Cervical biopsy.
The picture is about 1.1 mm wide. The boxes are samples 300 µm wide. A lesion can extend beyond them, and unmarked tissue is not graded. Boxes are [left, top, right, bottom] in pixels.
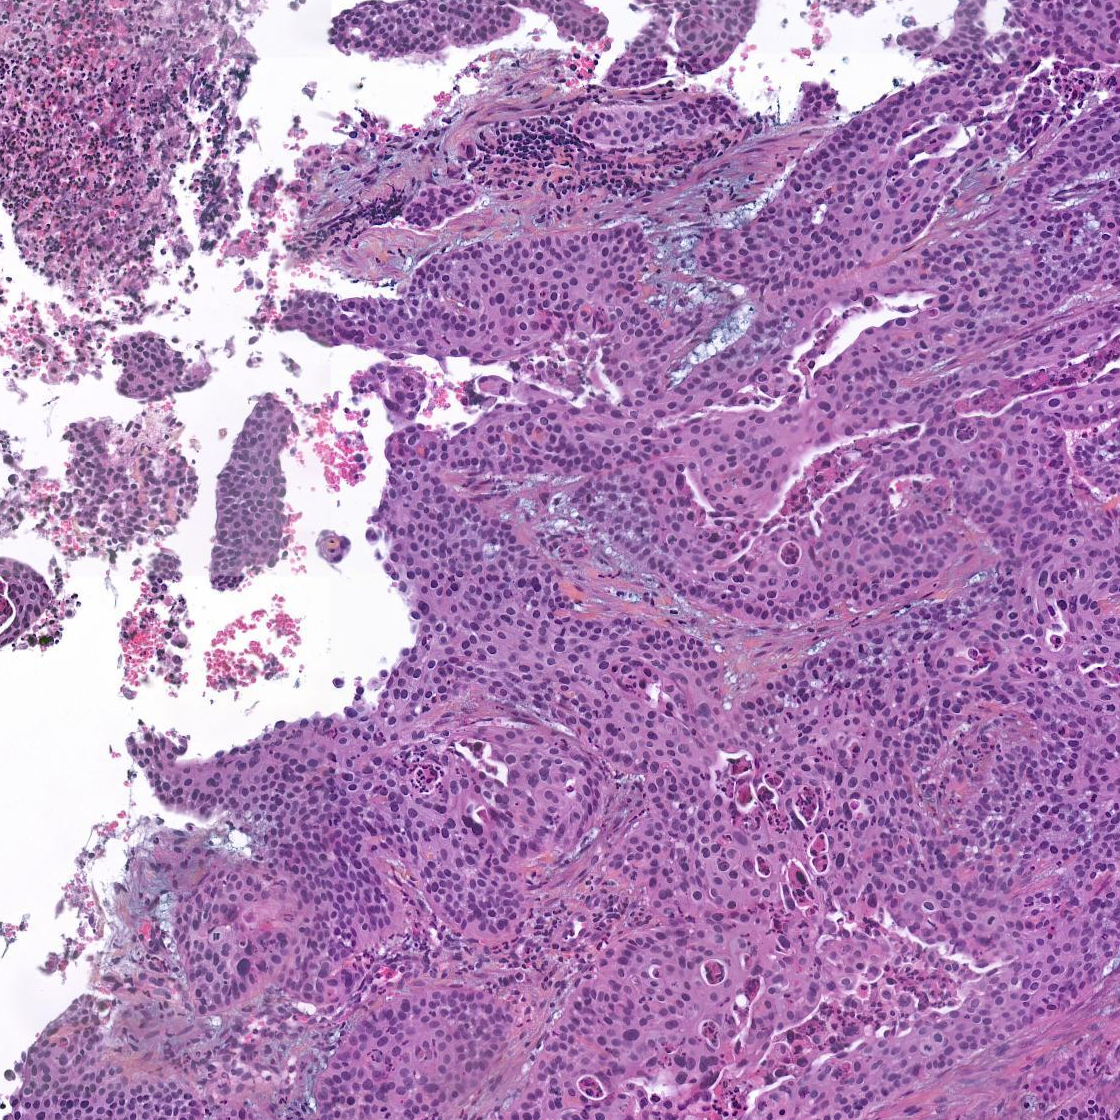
Invasive squamous carcinoma: [579, 552, 888, 861]